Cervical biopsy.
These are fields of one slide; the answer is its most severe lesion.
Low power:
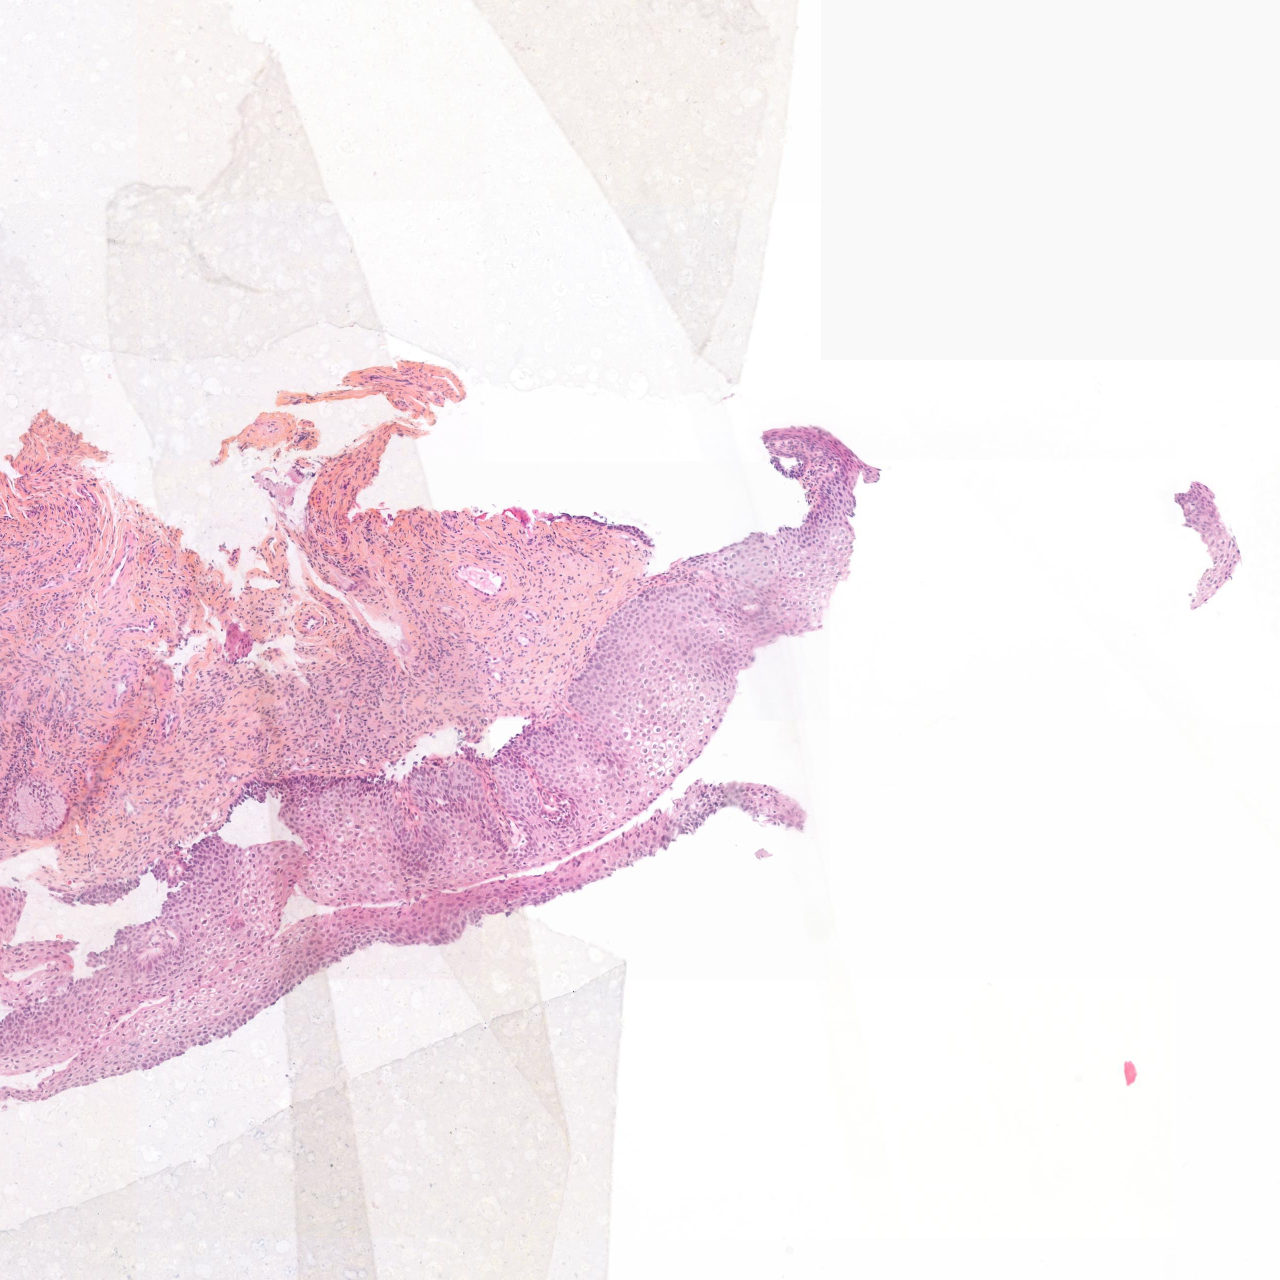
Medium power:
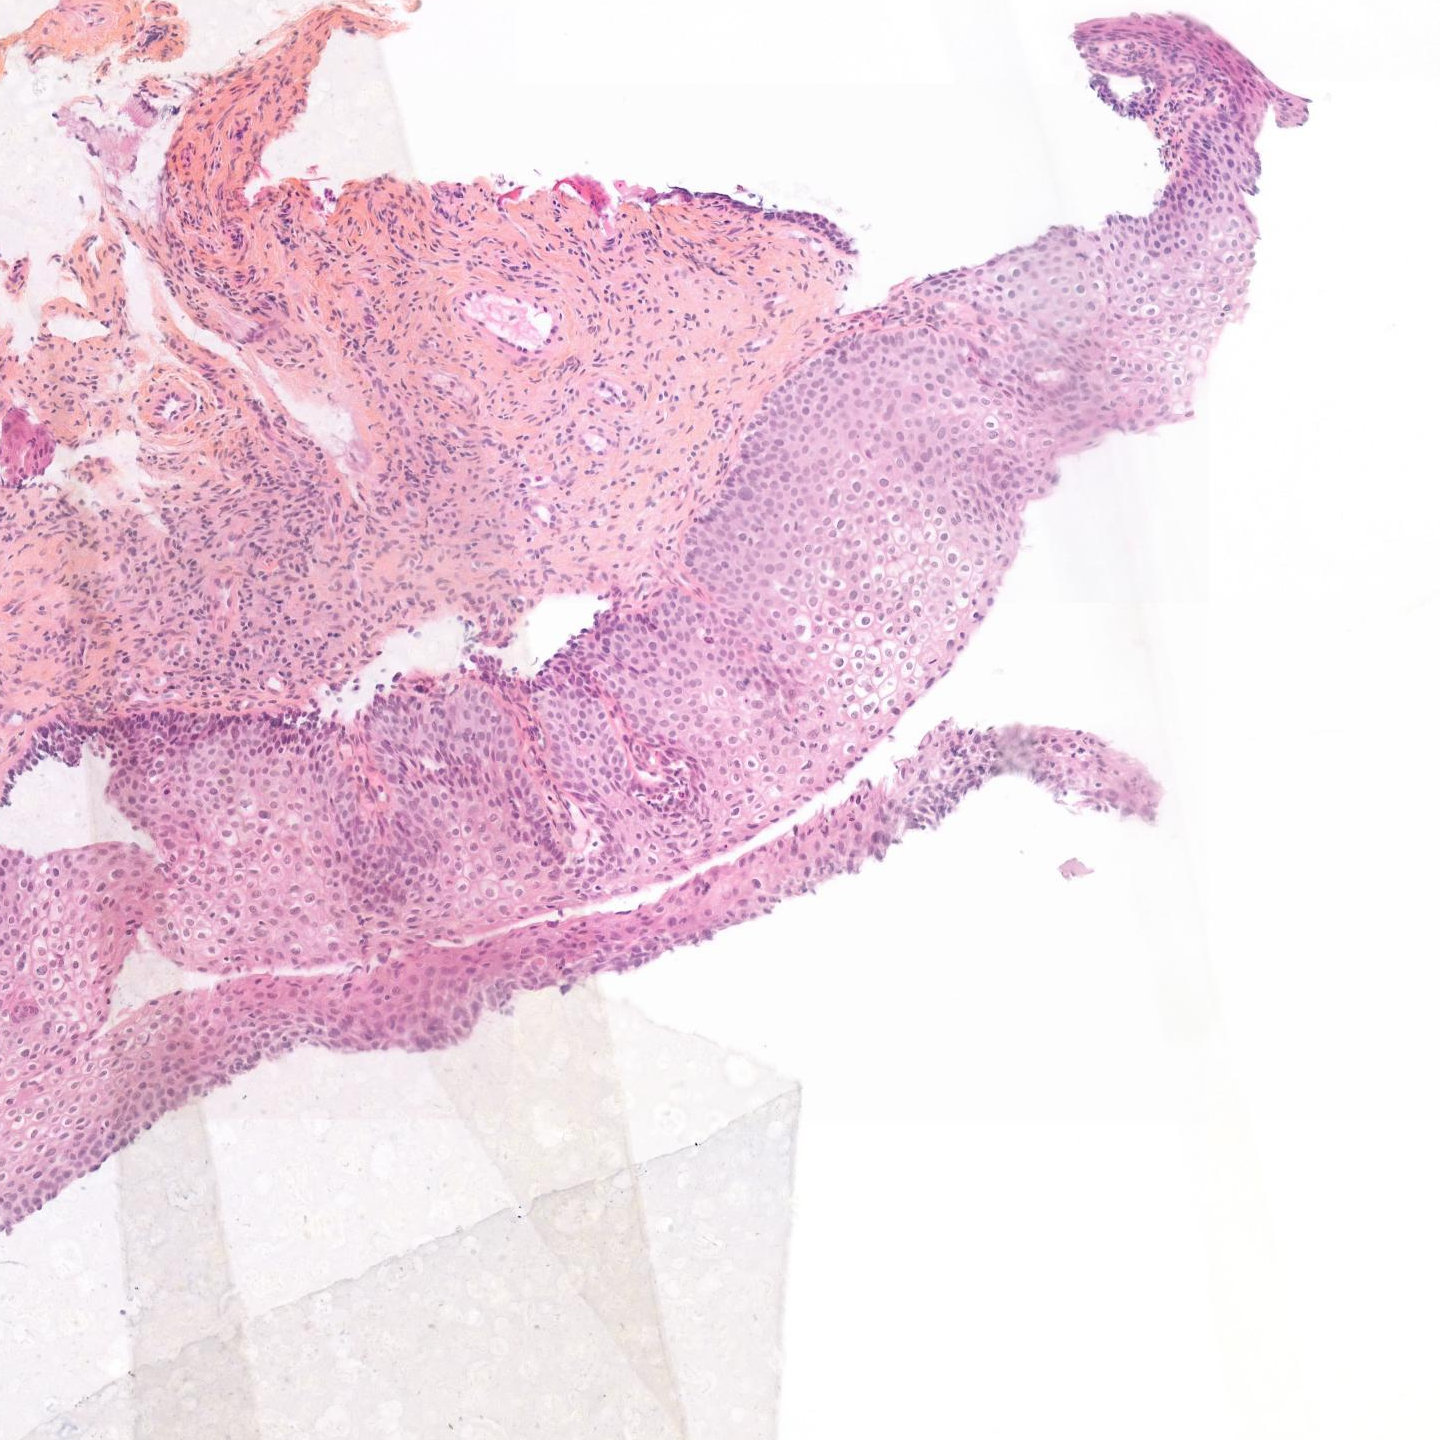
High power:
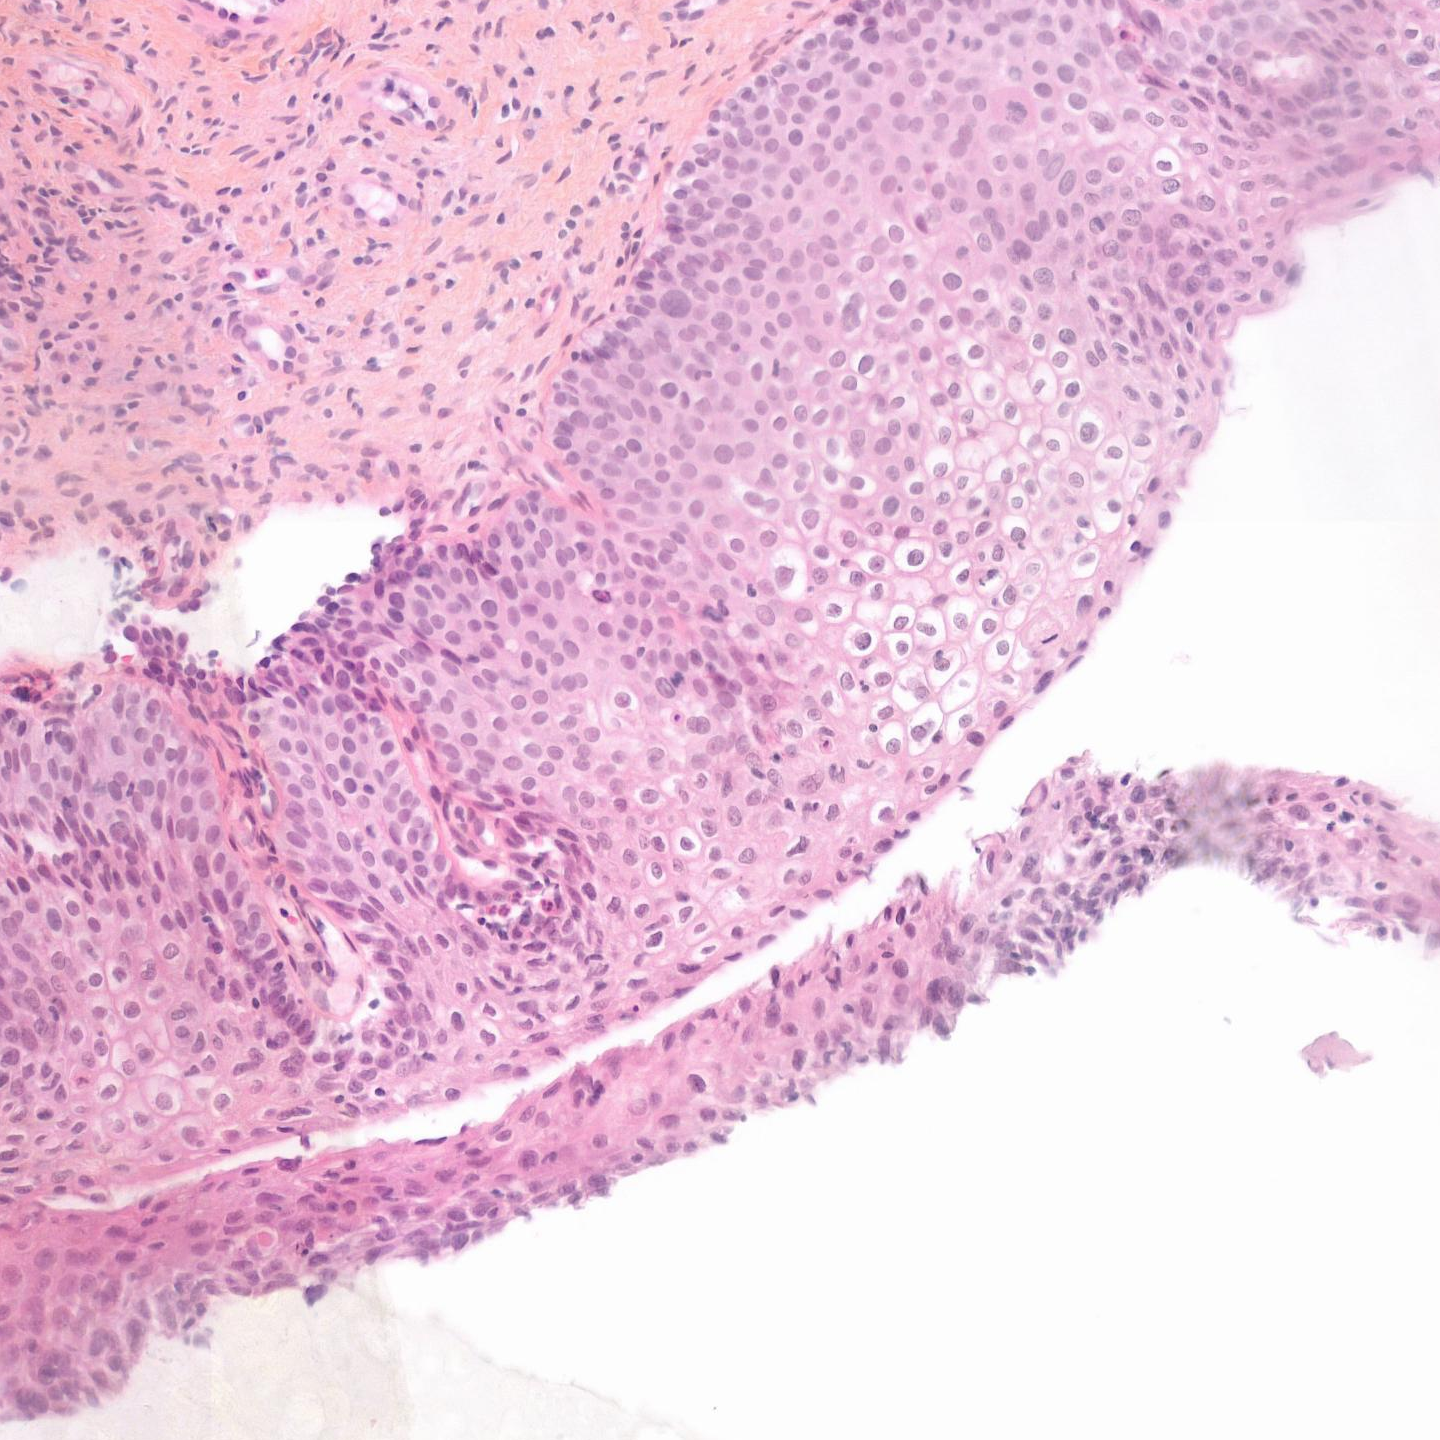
Most severe finding on the slide: LSIL (low-grade squamous intraepithelial lesion).